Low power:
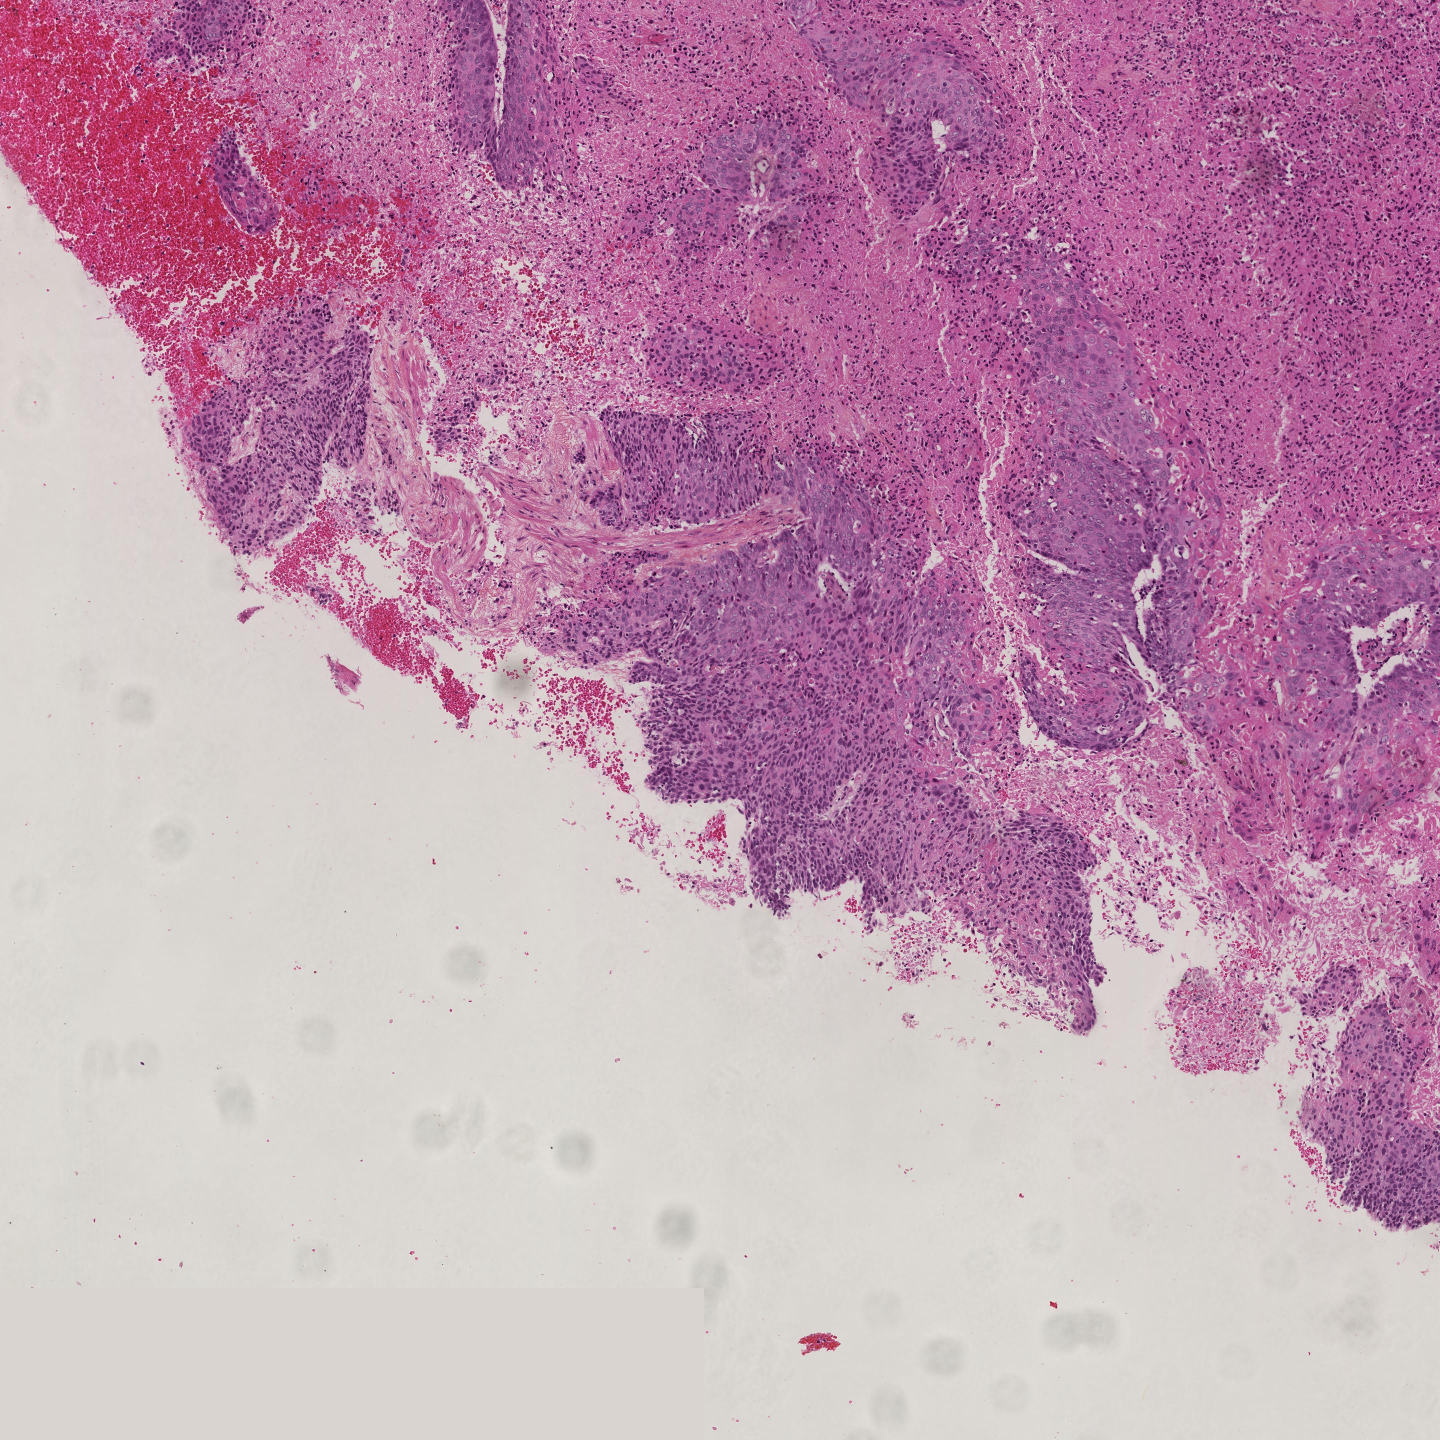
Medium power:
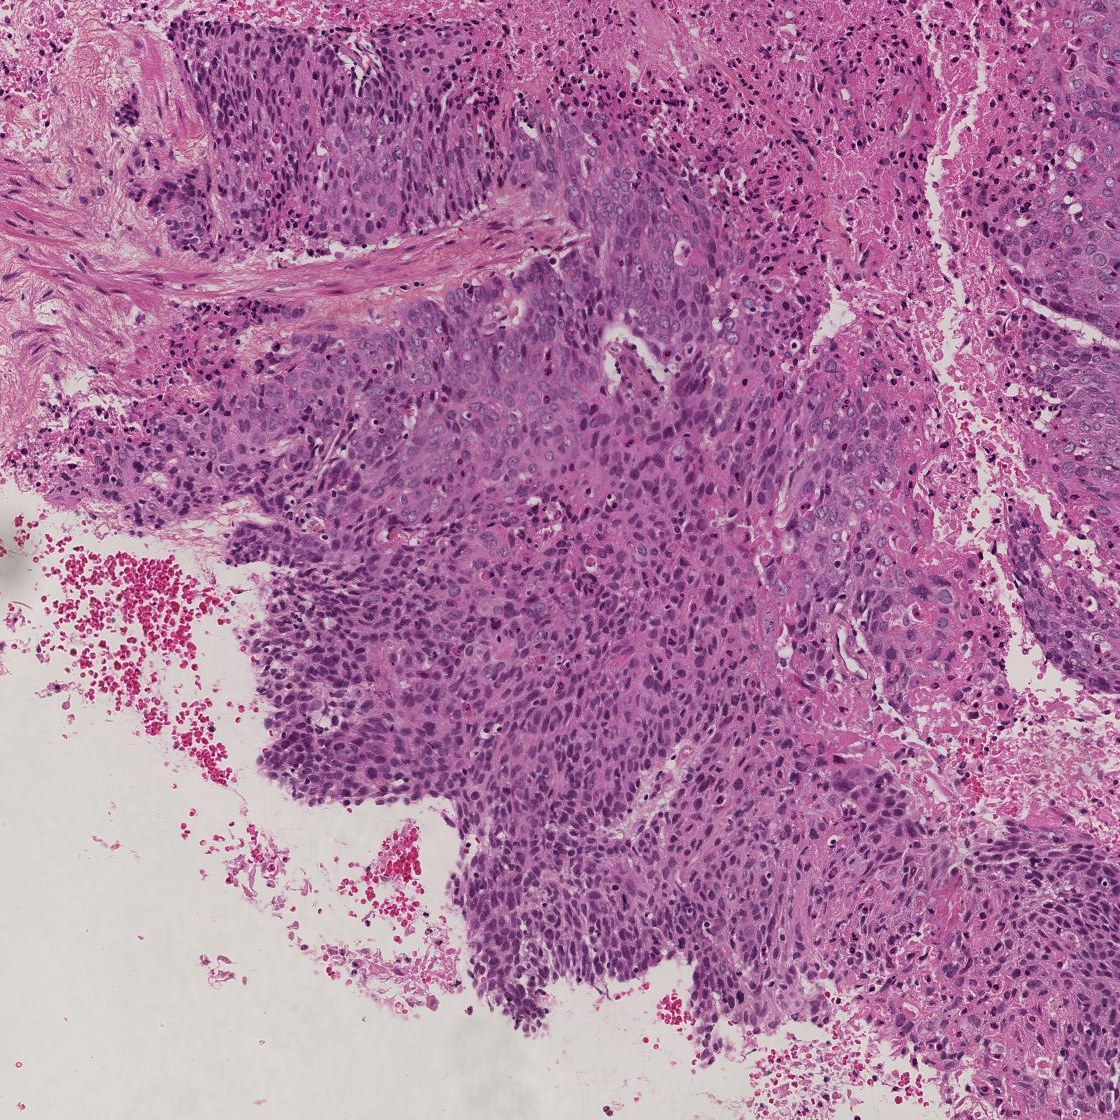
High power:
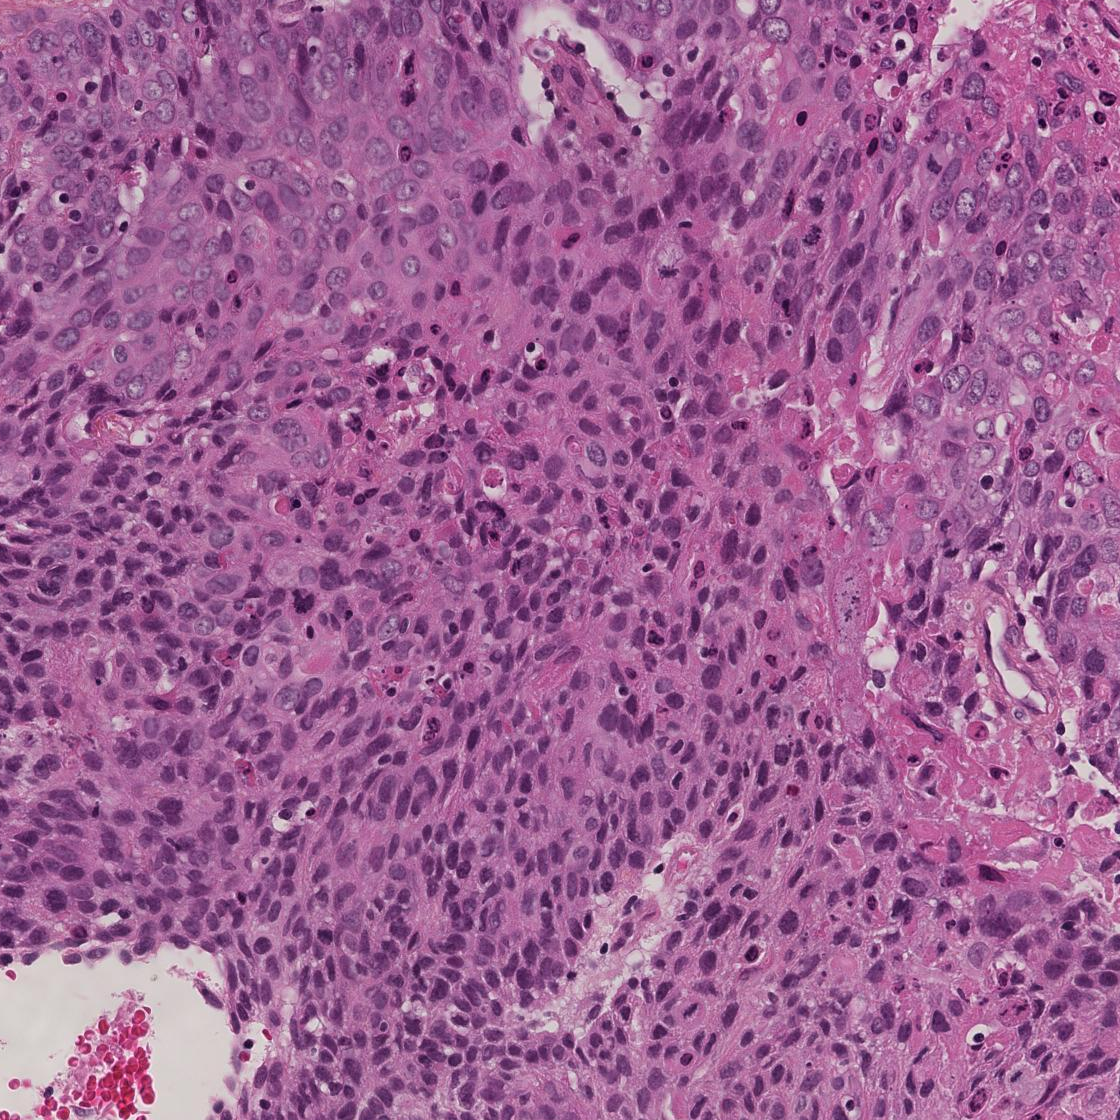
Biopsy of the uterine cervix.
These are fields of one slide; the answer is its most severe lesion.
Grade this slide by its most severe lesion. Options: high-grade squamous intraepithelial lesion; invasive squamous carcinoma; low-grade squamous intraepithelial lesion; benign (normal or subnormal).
Invasive squamous carcinoma.